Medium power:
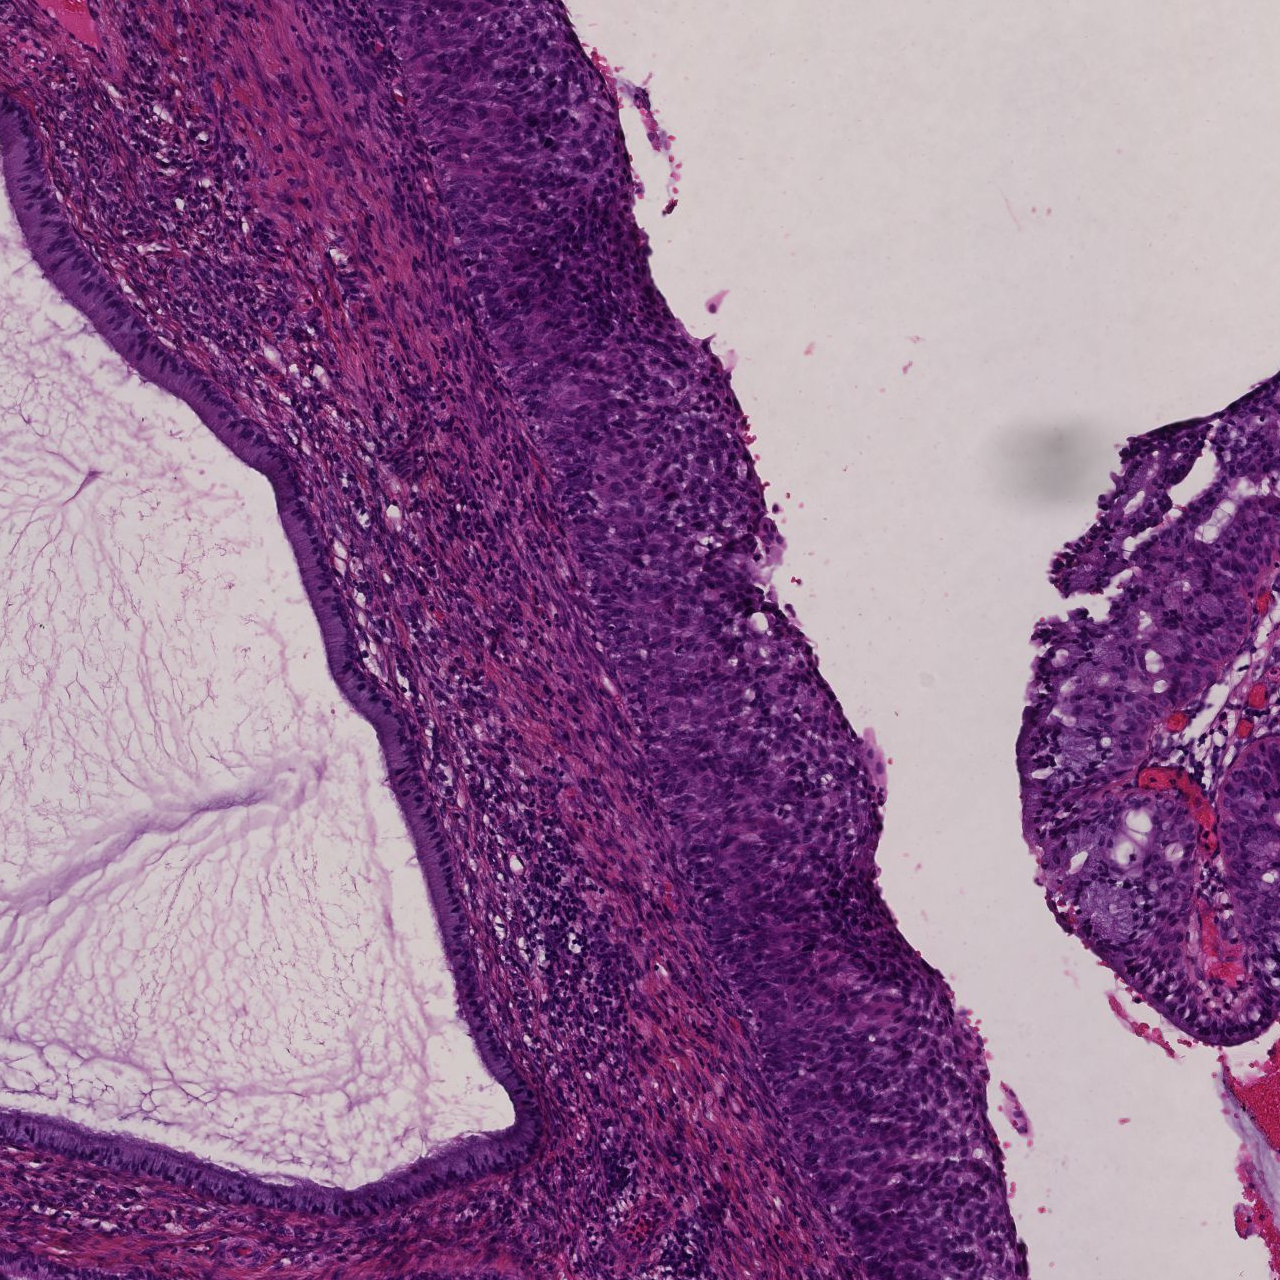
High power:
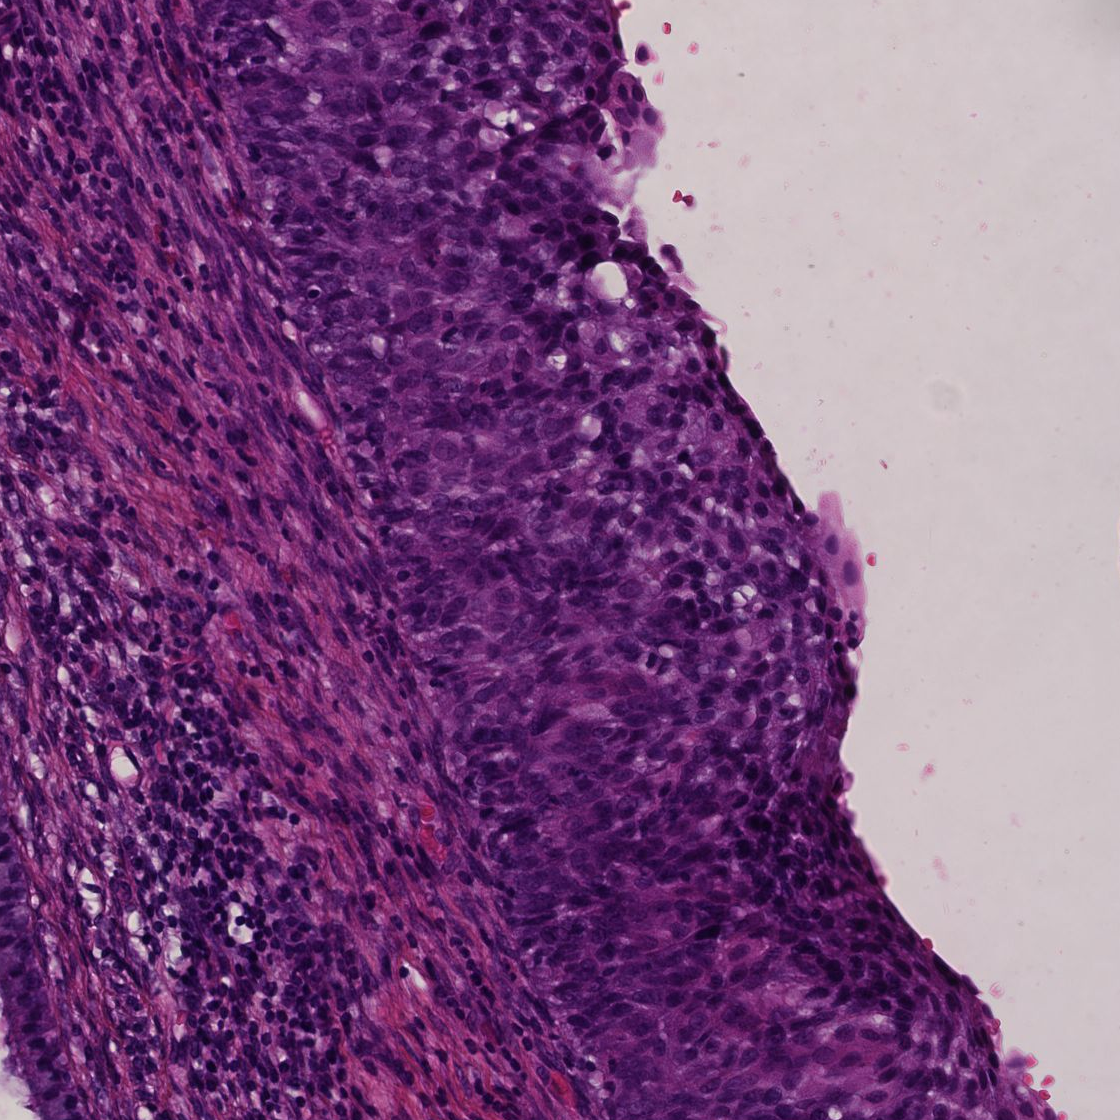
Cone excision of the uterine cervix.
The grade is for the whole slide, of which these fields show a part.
Slide grade: high-grade squamous intraepithelial lesion.